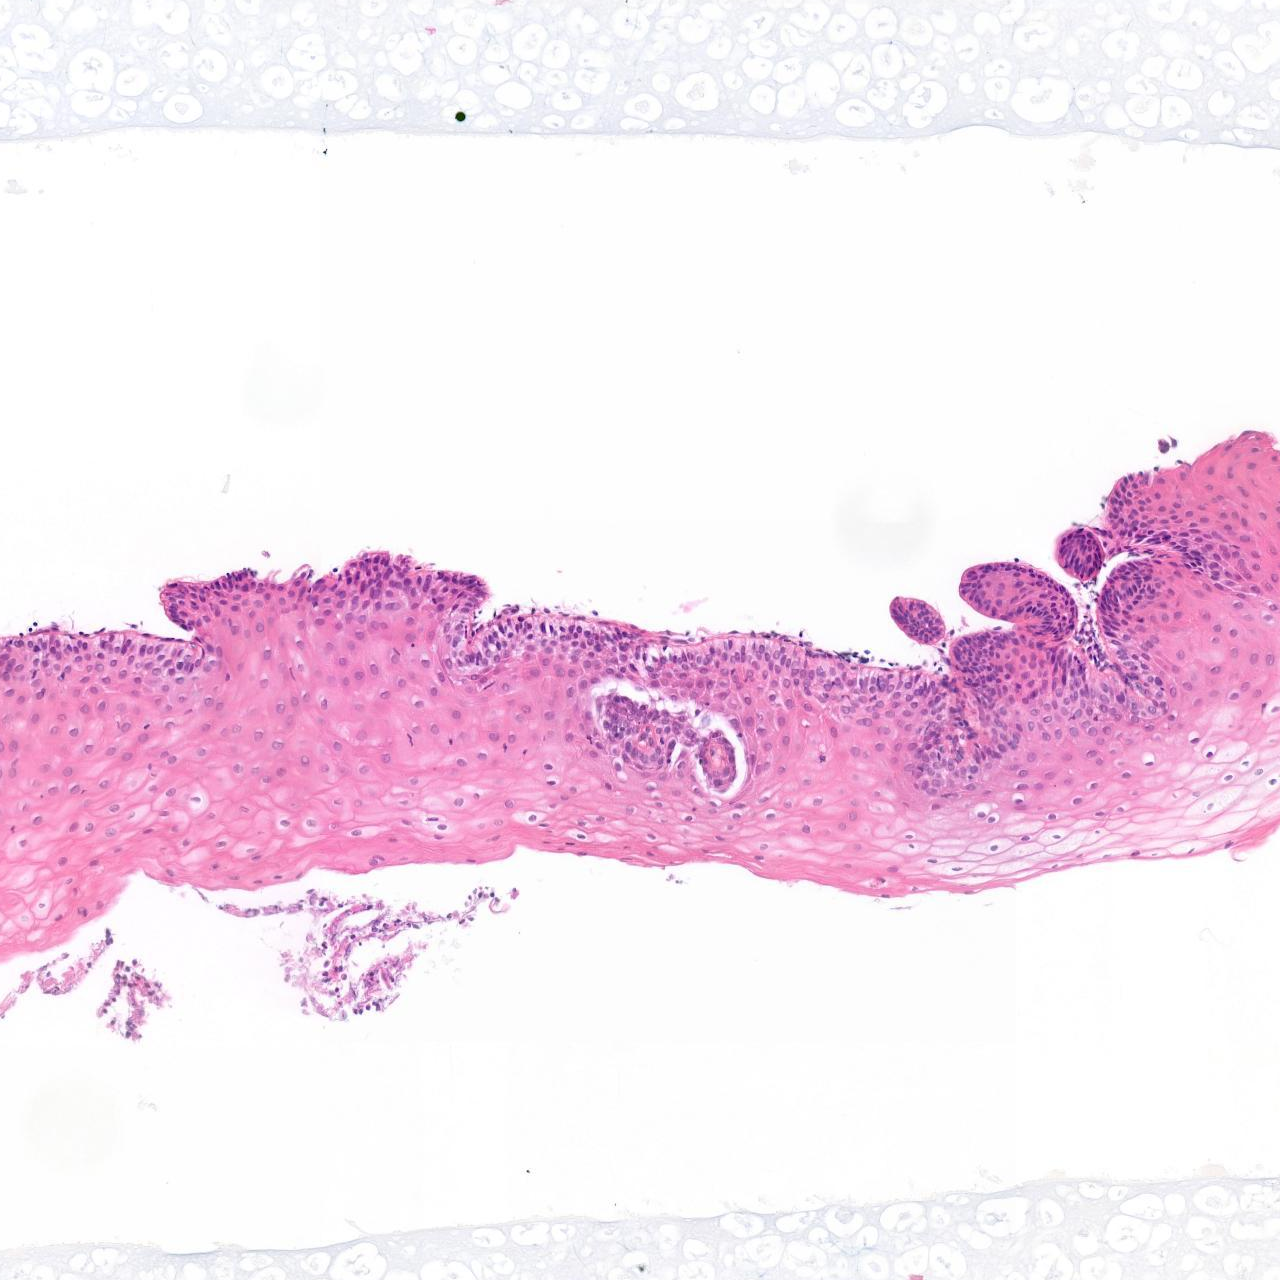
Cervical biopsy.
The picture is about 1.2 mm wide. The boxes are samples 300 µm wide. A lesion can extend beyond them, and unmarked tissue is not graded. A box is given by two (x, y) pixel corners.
Benign: (513, 556)-(823, 865); (913, 572)-(1223, 881); (65, 580)-(375, 889)